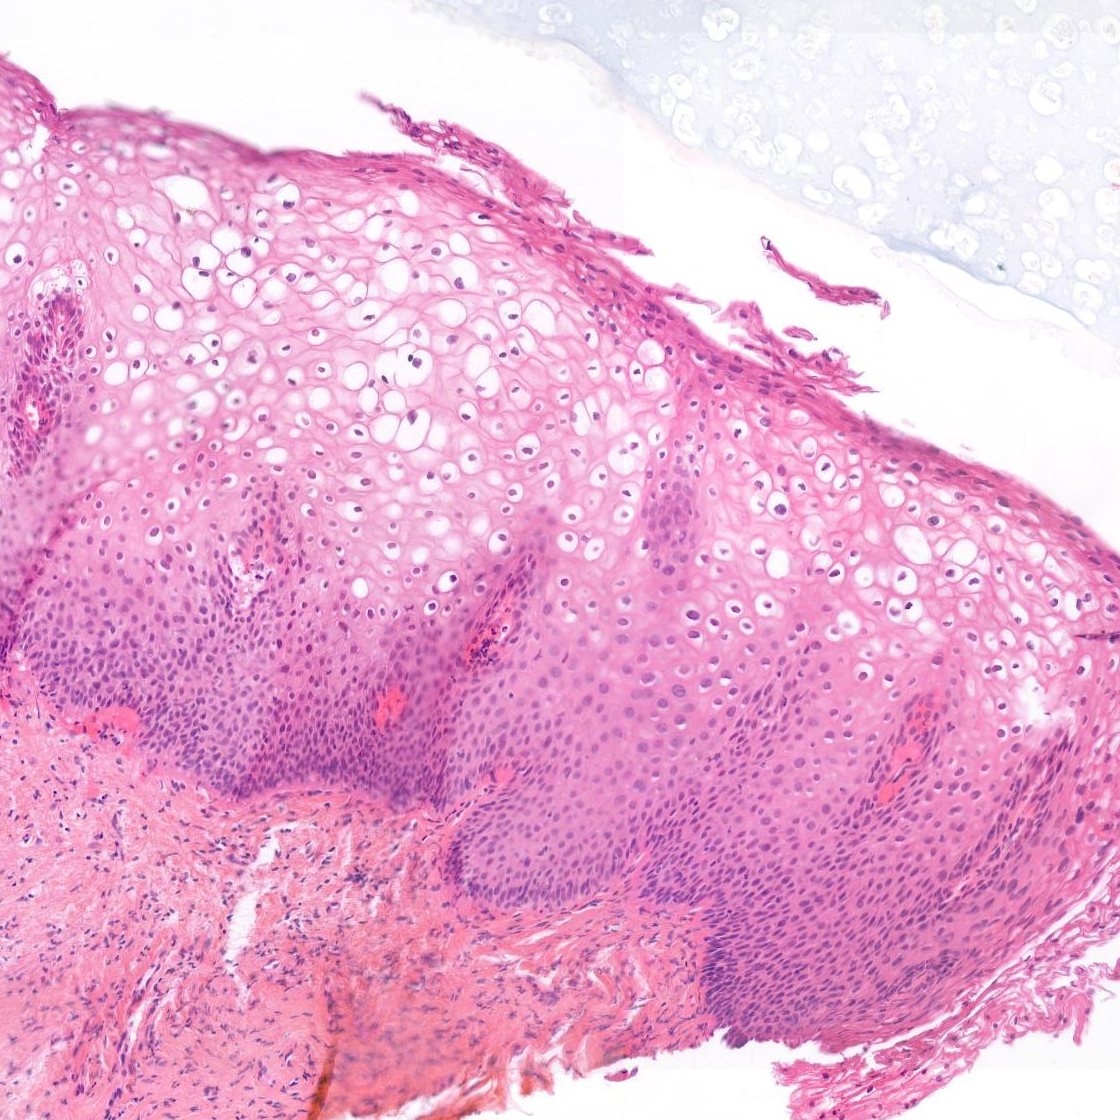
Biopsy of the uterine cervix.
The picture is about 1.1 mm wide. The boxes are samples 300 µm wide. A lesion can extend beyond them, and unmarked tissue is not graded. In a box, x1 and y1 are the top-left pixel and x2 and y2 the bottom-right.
Low-grade squamous intraepithelial lesion: x1=324 y1=271 x2=634 y2=580; x1=771 y1=467 x2=1080 y2=776; x1=0 y1=527 x2=214 y2=837